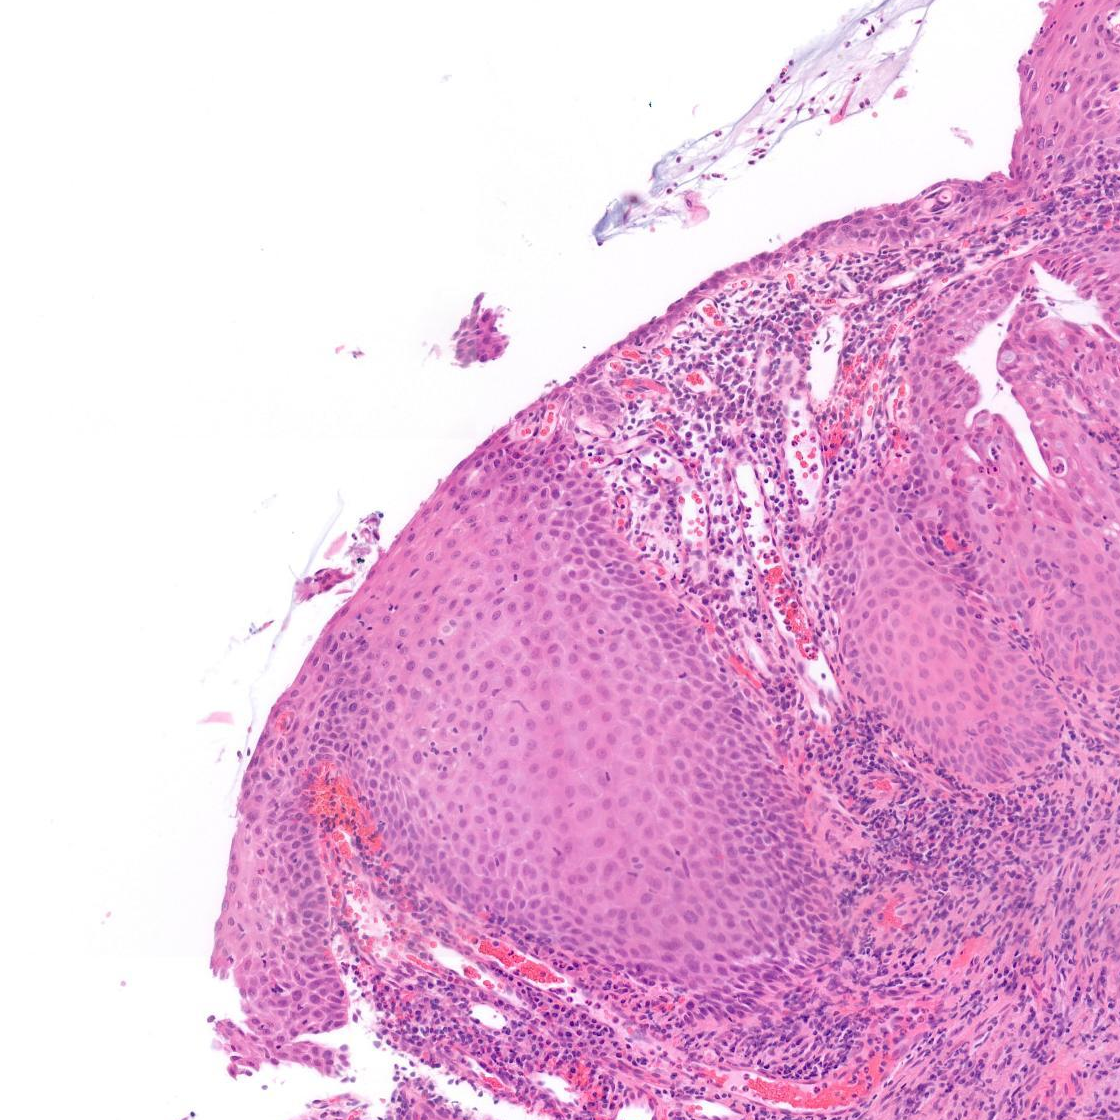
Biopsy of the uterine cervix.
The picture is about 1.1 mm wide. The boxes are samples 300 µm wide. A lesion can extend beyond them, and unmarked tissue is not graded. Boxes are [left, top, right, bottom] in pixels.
Benign: [647, 688, 957, 997]